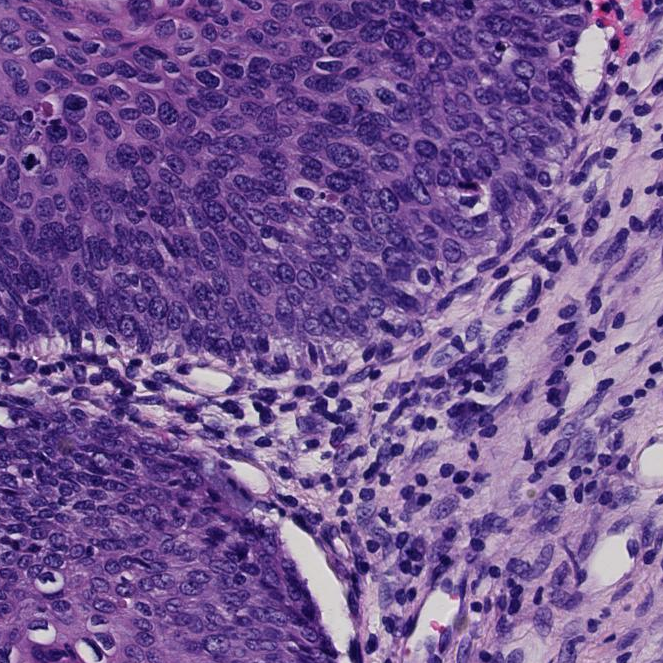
Cervical biopsy.
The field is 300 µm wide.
HSIL (high-grade squamous intraepithelial lesion).